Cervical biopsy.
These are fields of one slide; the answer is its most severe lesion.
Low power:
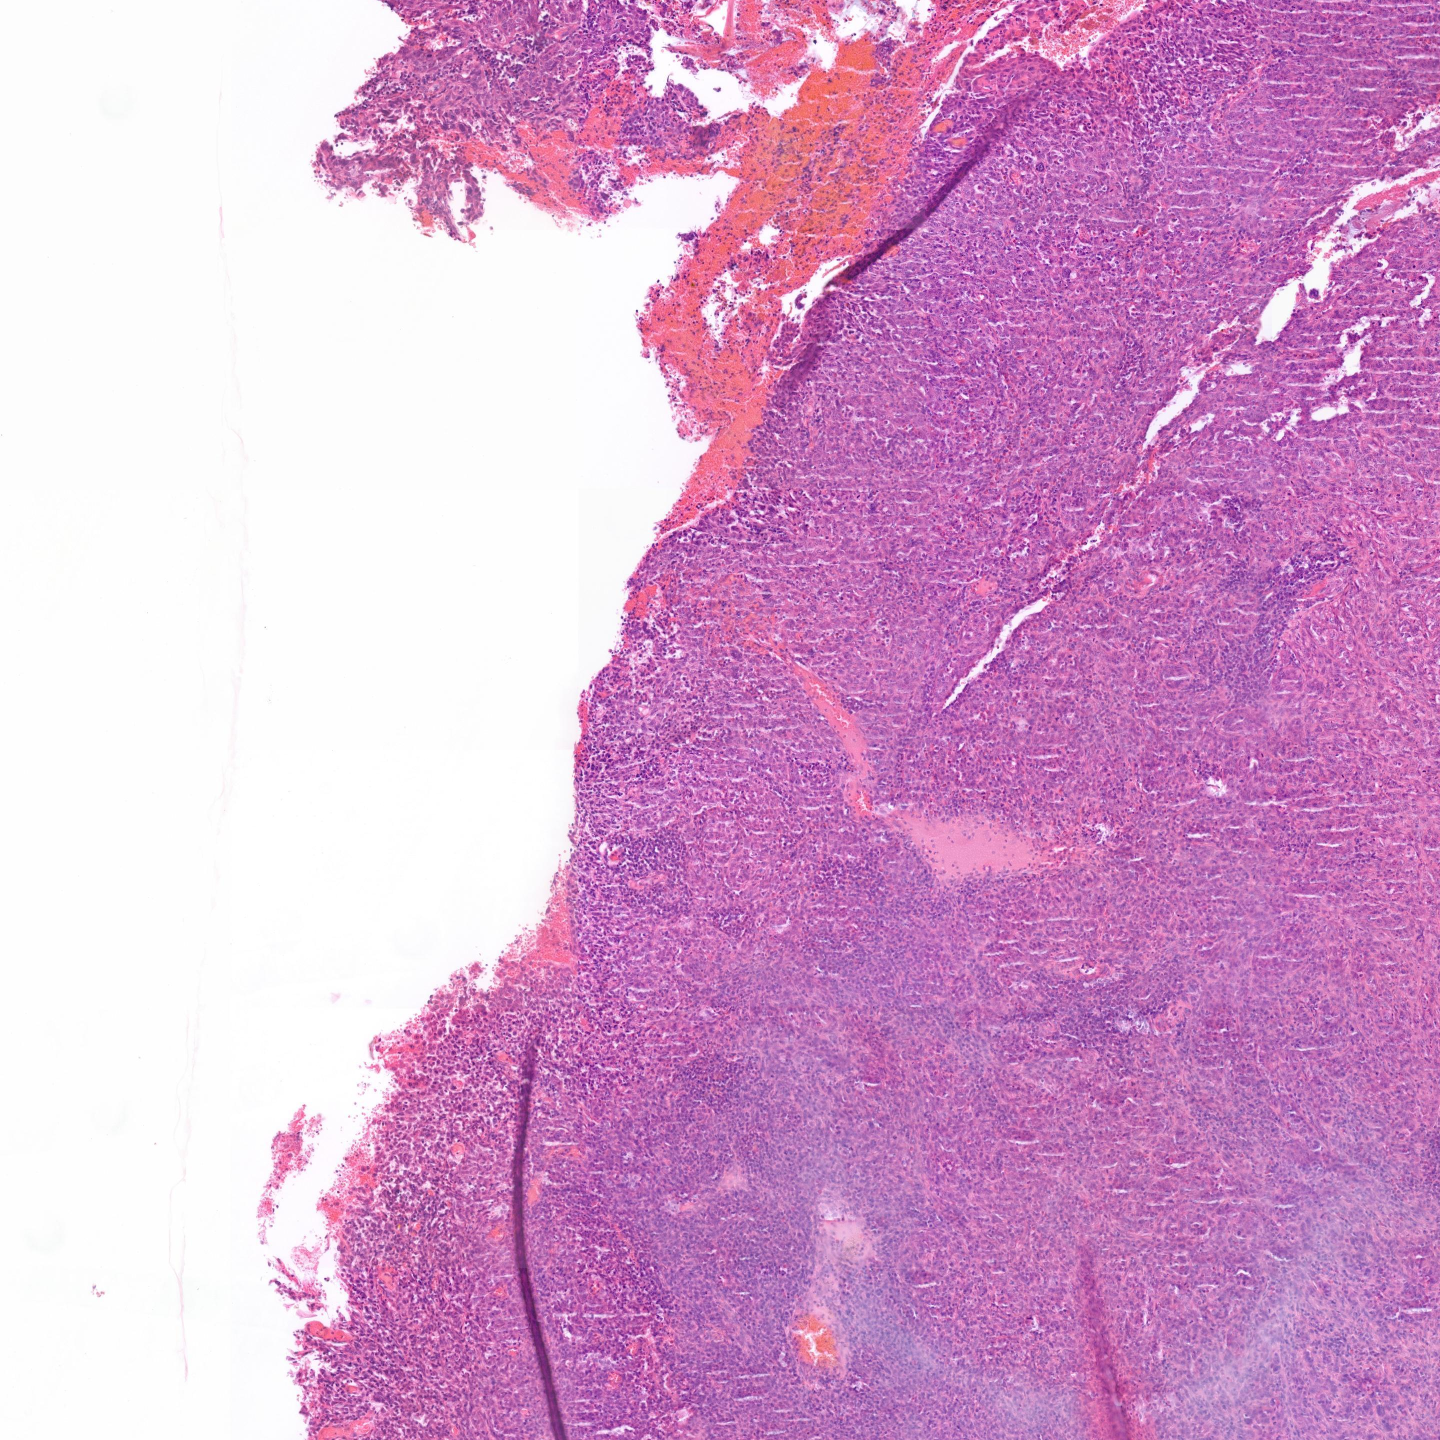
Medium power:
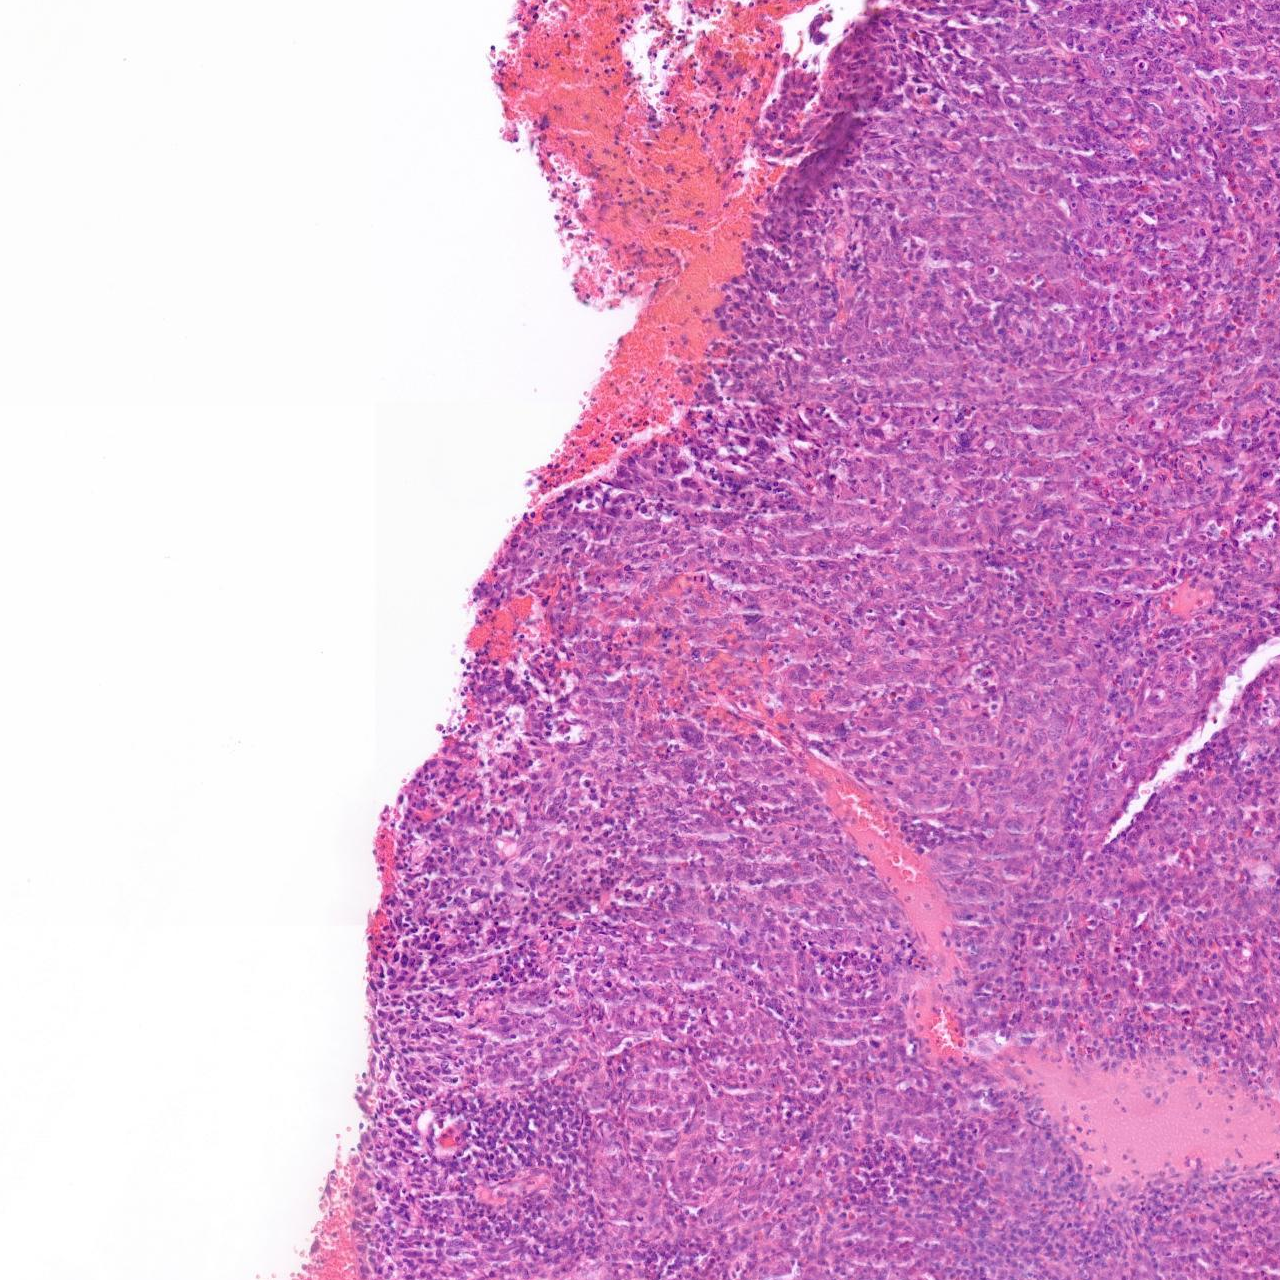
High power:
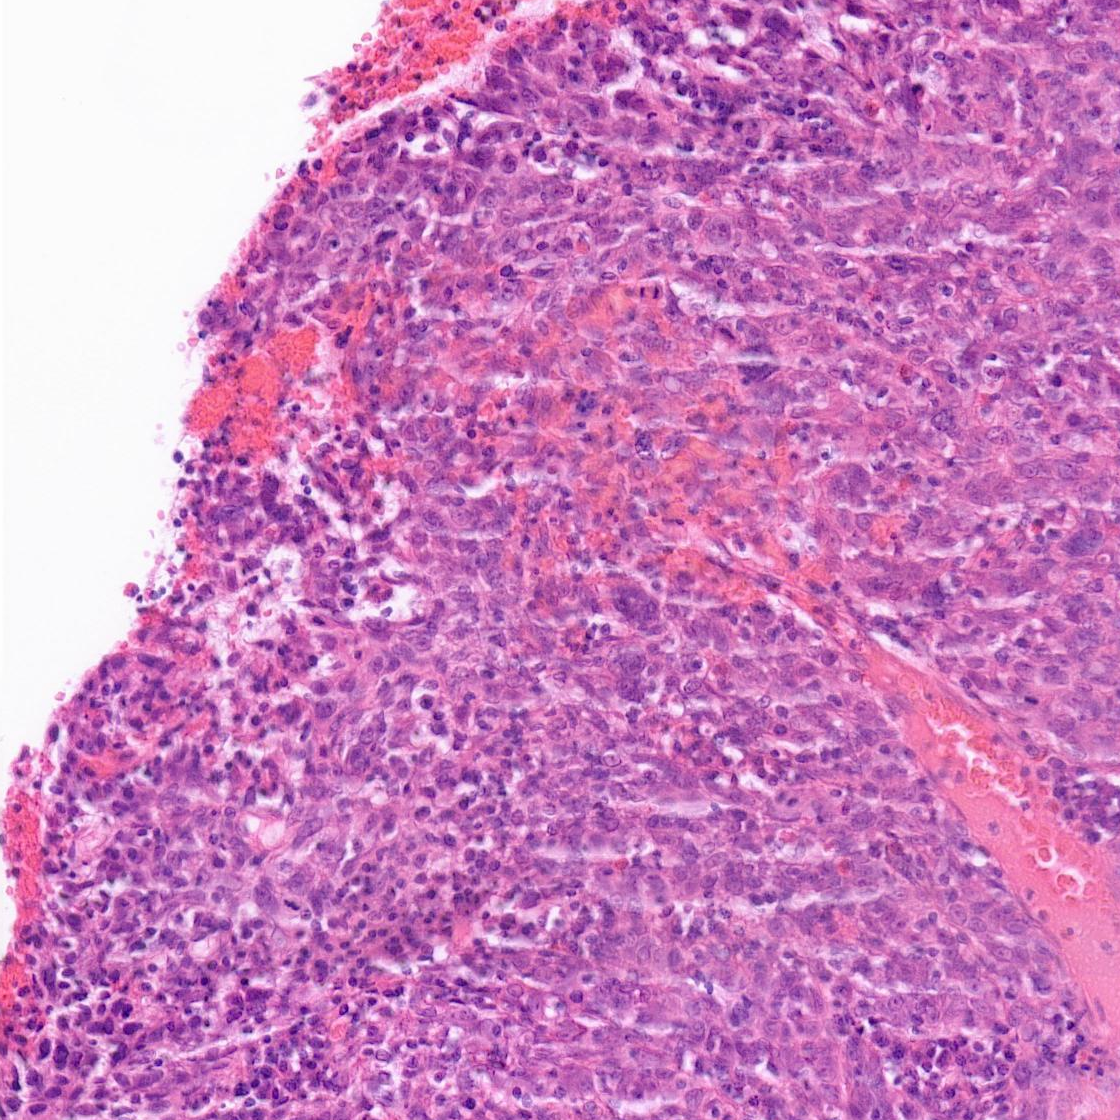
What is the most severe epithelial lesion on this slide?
Slide grade: invasive squamous carcinoma.